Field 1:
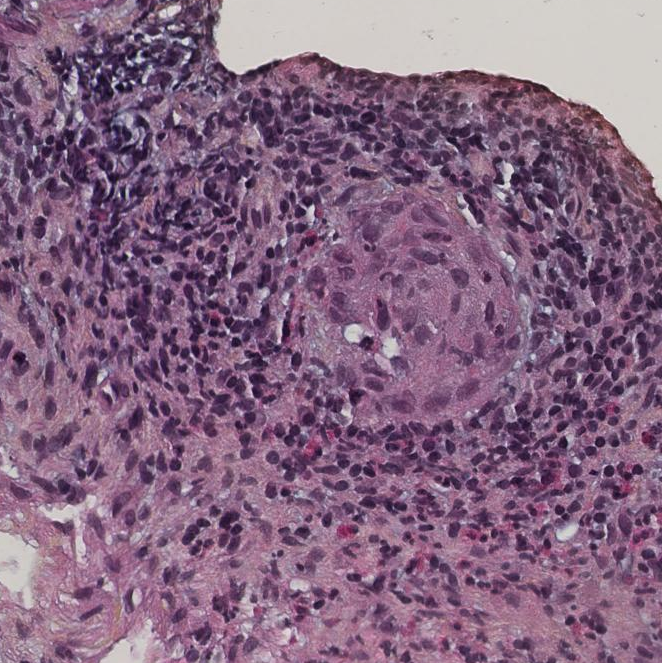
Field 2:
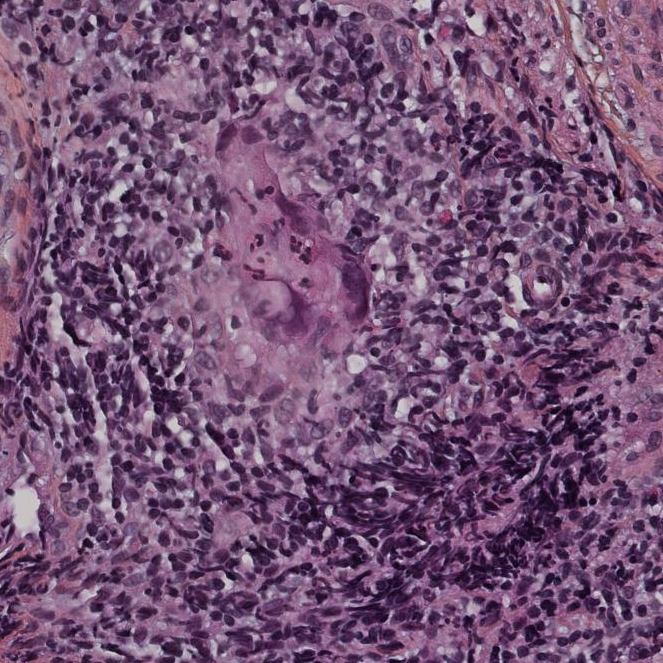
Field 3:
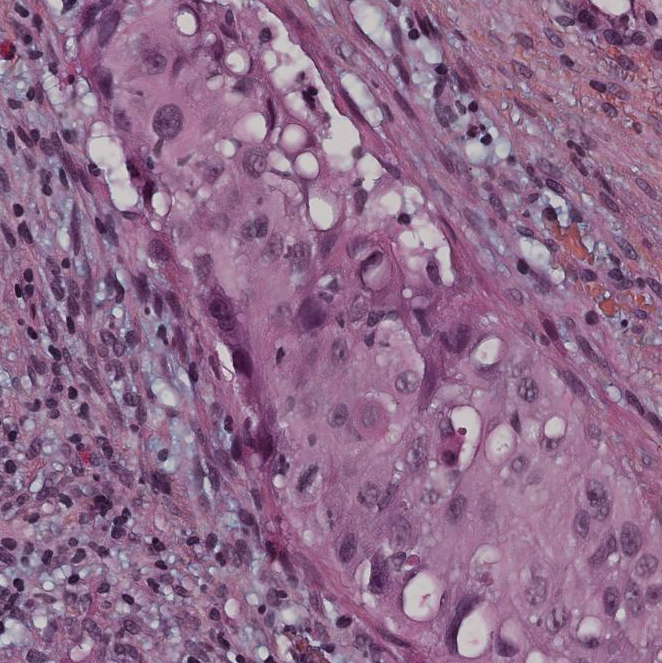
Cervical biopsy.
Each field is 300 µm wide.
Field 1: invasive cancer (squamous carcinoma).
Field 2: invasive cancer (squamous carcinoma).
Field 3: invasive cancer (squamous carcinoma).